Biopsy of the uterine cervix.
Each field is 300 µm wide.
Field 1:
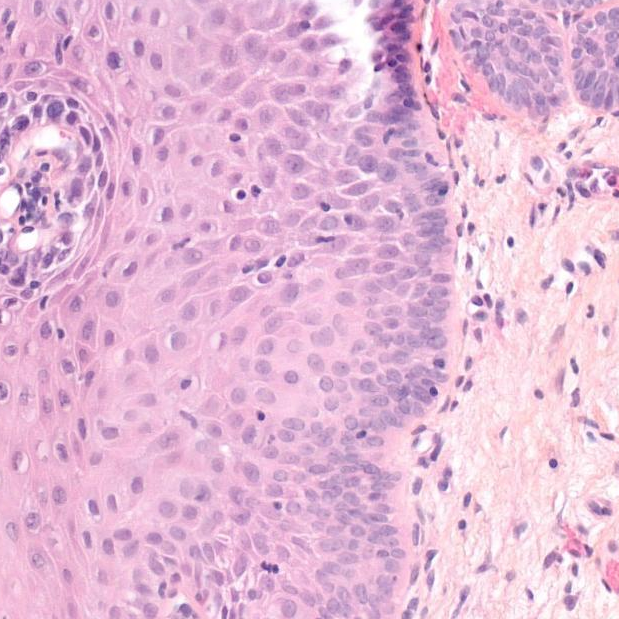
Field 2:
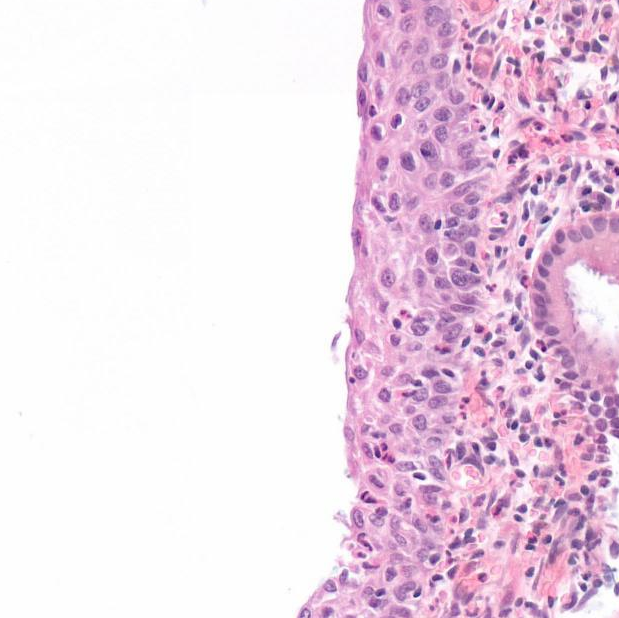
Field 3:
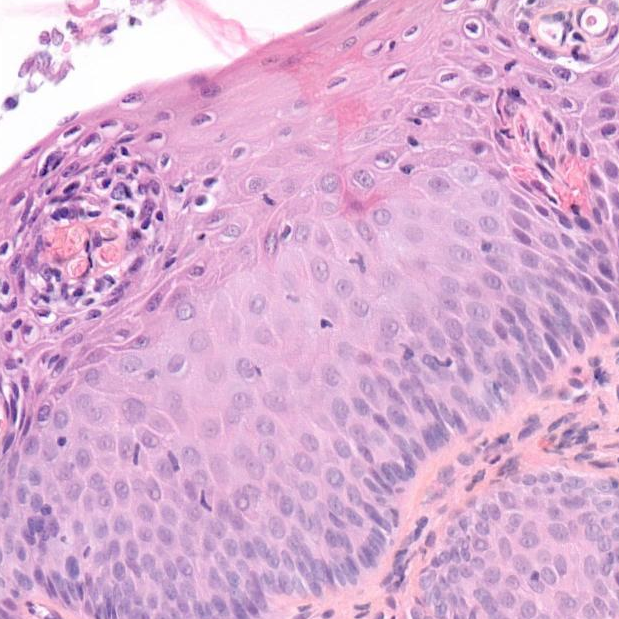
Field 1: benign (normal or subnormal).
Field 2: LSIL (low-grade squamous intraepithelial lesion).
Field 3: benign (normal or subnormal).